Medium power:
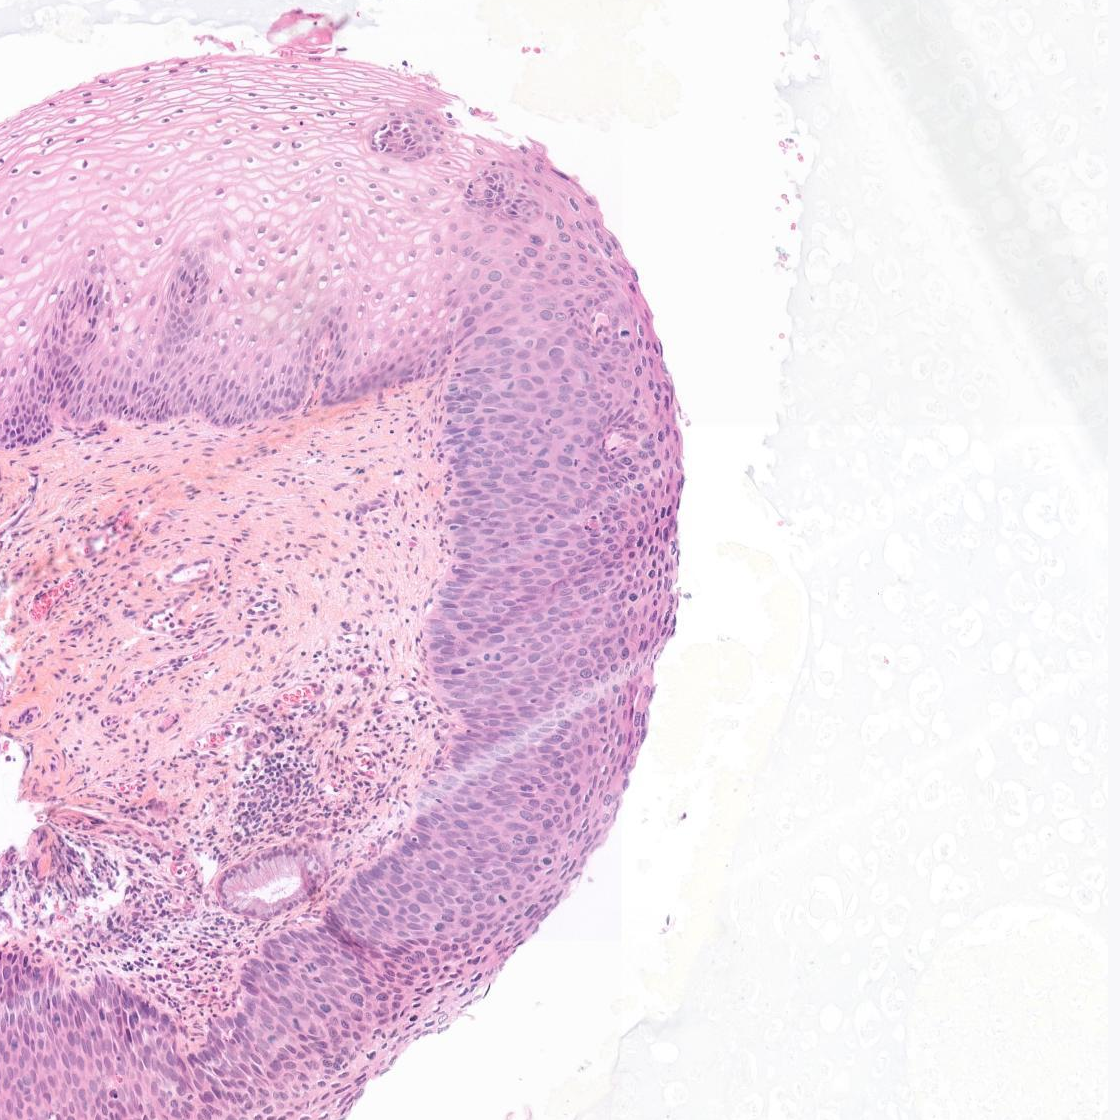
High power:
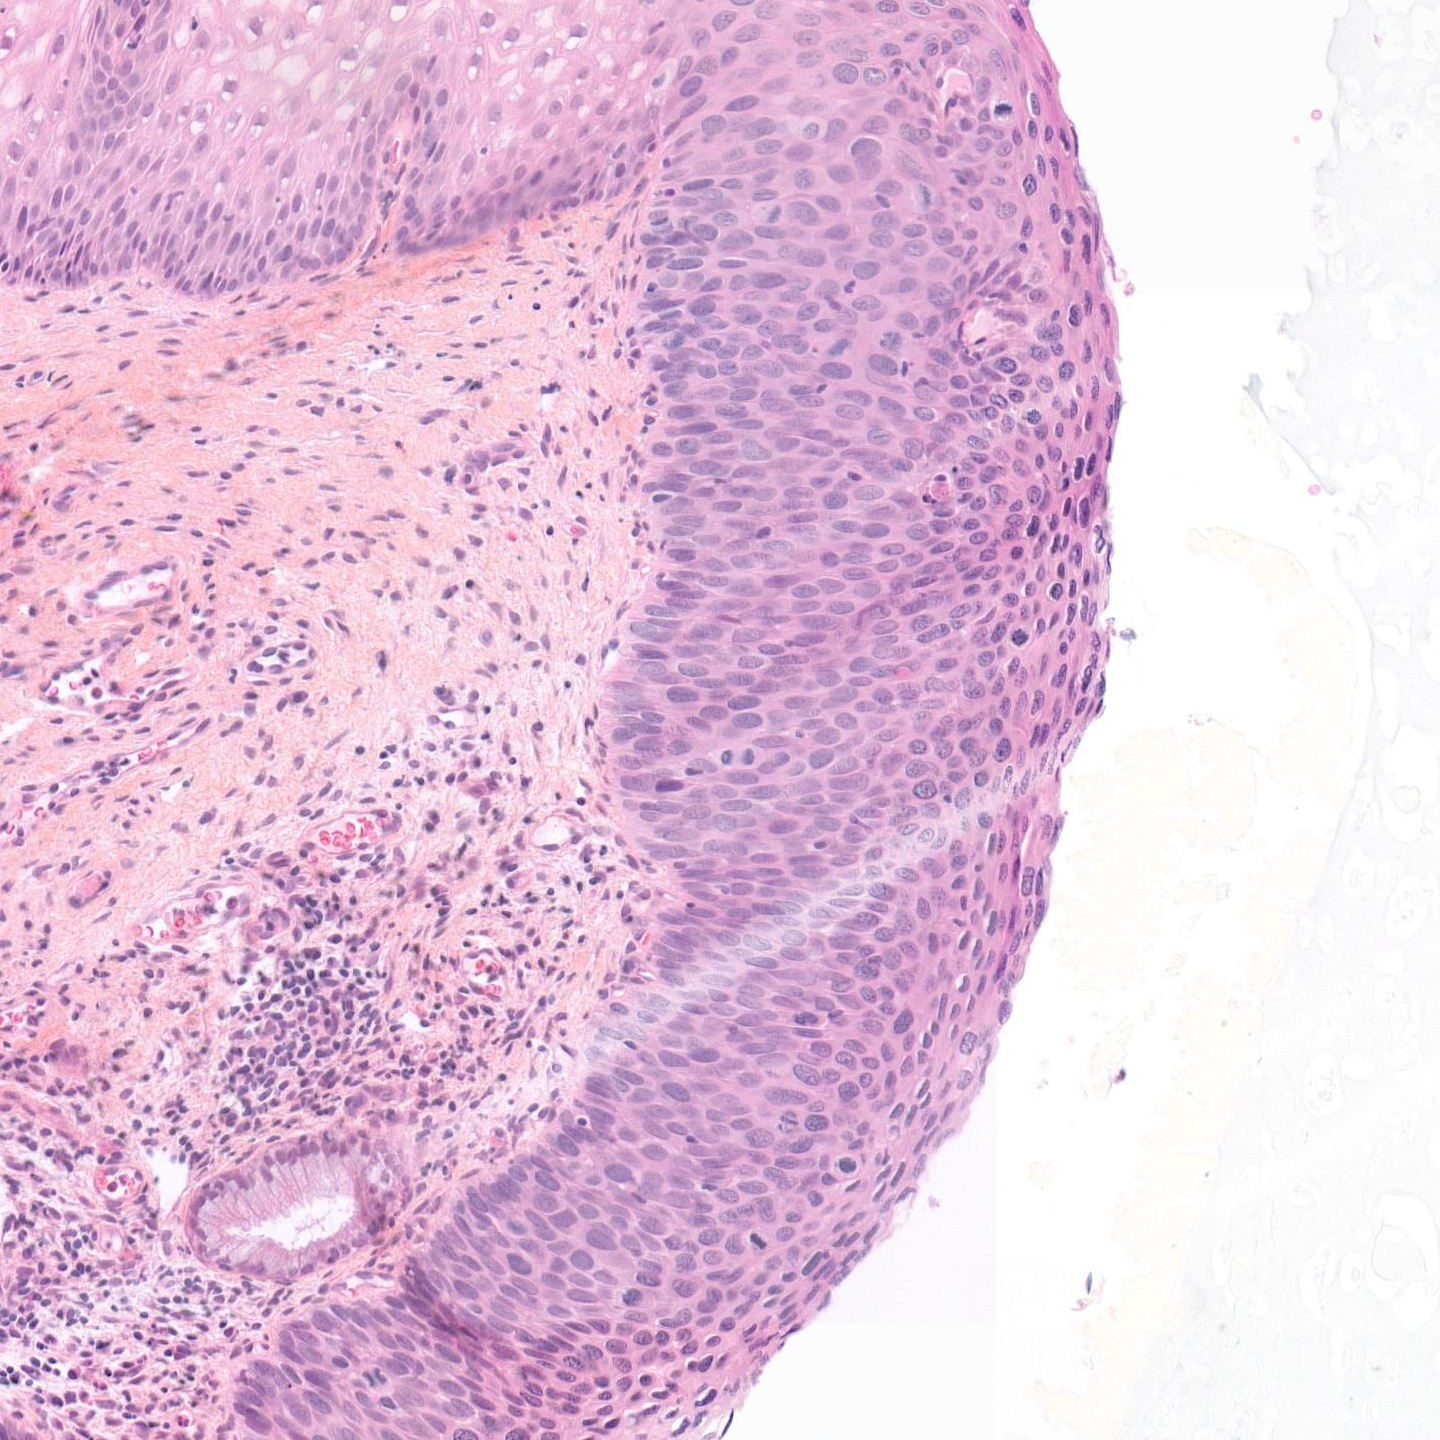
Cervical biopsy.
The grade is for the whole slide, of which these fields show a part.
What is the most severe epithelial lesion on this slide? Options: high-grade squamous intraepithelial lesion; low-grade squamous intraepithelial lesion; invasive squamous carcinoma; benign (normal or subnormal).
High-grade squamous intraepithelial lesion.